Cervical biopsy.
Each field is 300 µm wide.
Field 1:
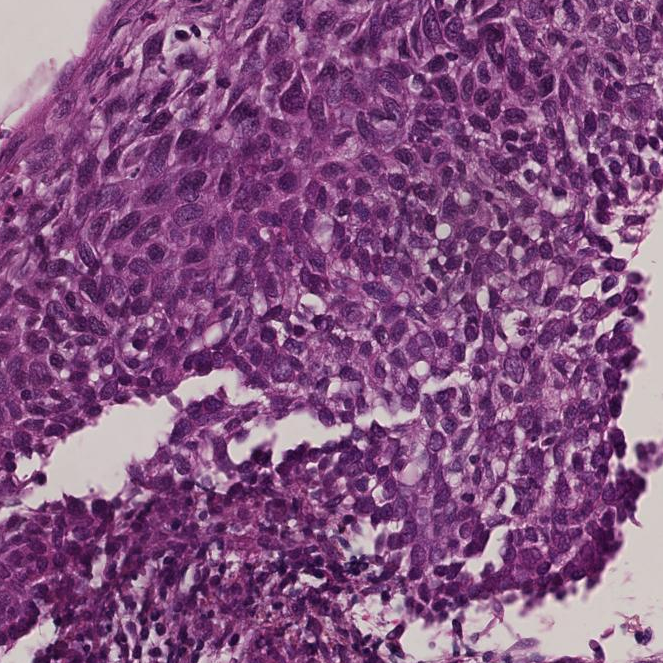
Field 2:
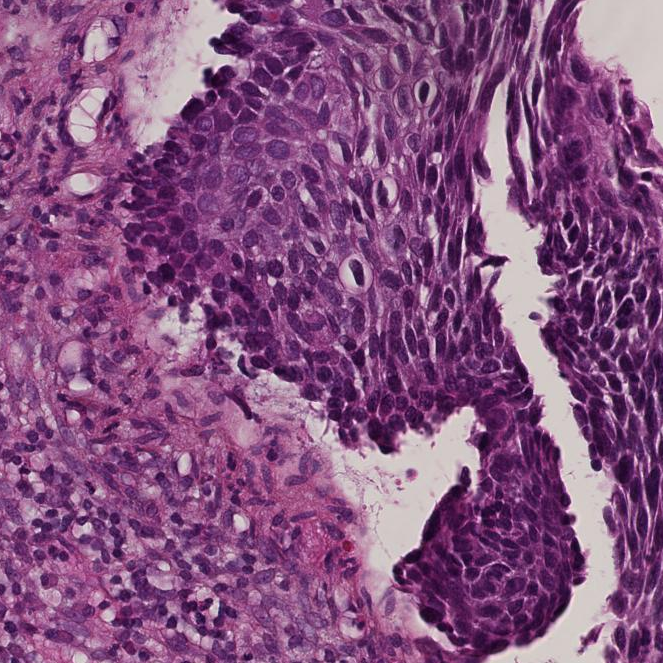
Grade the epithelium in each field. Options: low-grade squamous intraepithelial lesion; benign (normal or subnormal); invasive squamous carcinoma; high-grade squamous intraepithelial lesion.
Field 1: high-grade squamous intraepithelial lesion.
Field 2: high-grade squamous intraepithelial lesion.